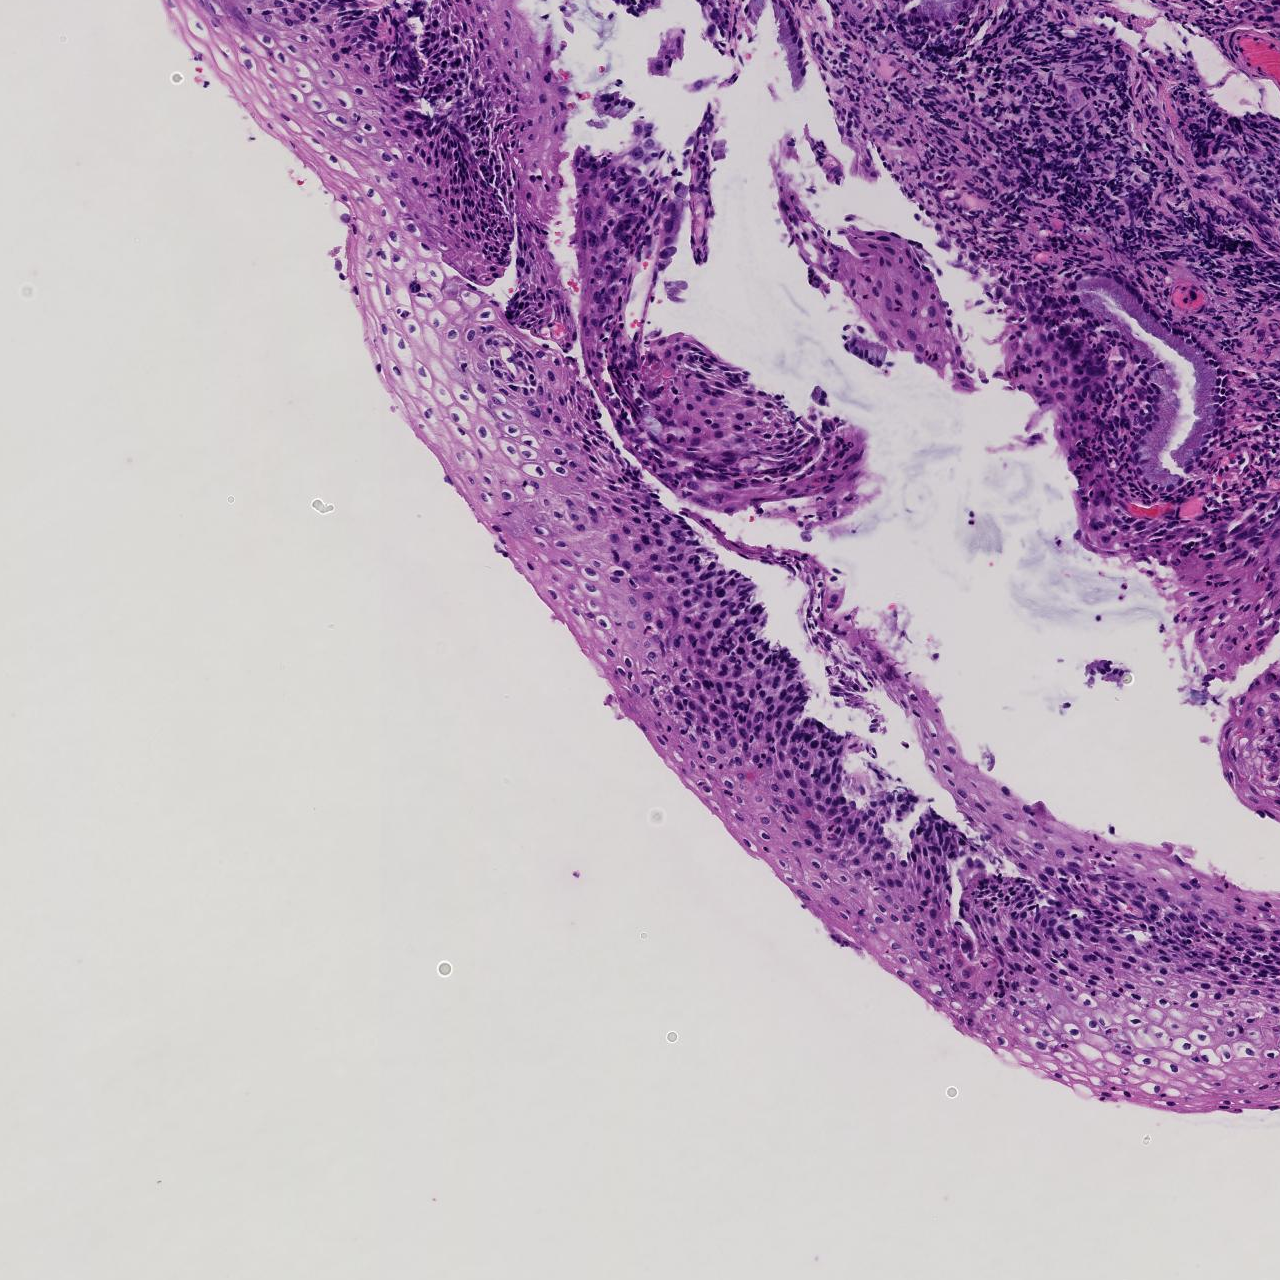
Cervical biopsy.
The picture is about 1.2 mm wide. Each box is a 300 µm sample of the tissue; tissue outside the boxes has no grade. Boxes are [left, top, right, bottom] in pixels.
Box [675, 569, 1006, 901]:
Benign.